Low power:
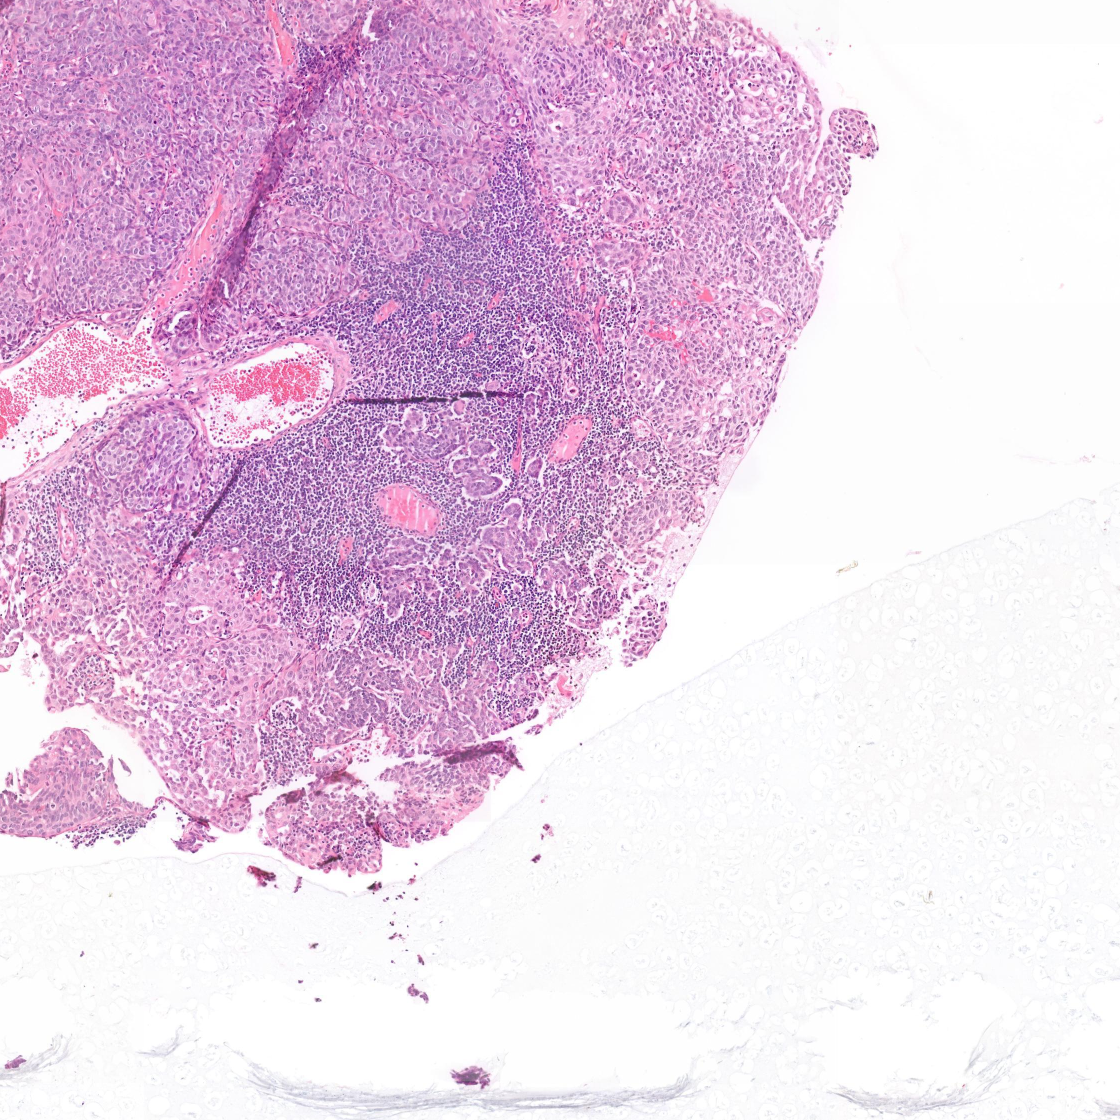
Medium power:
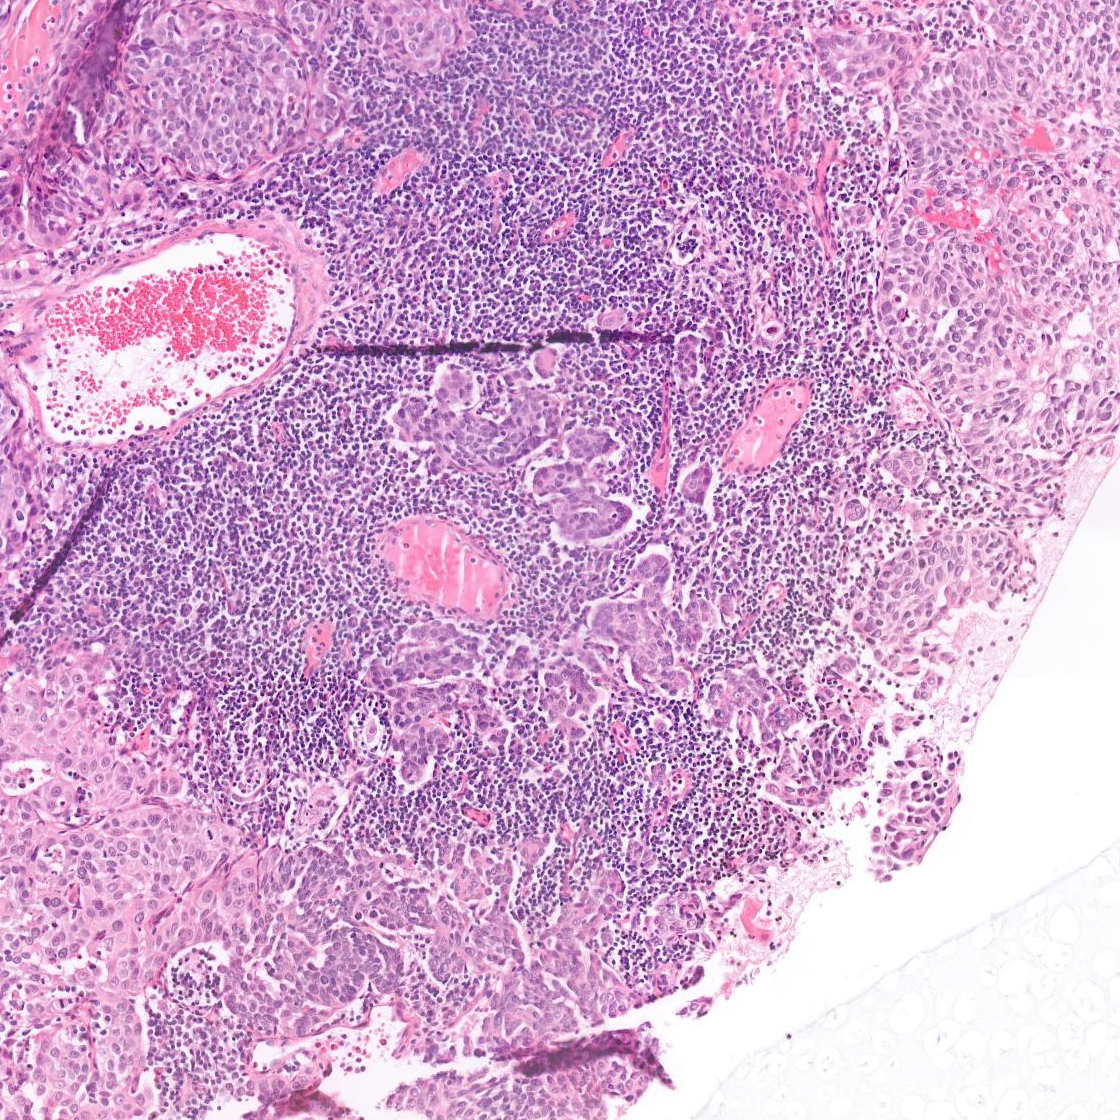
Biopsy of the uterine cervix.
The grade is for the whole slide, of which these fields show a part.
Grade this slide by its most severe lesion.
Invasive squamous carcinoma.